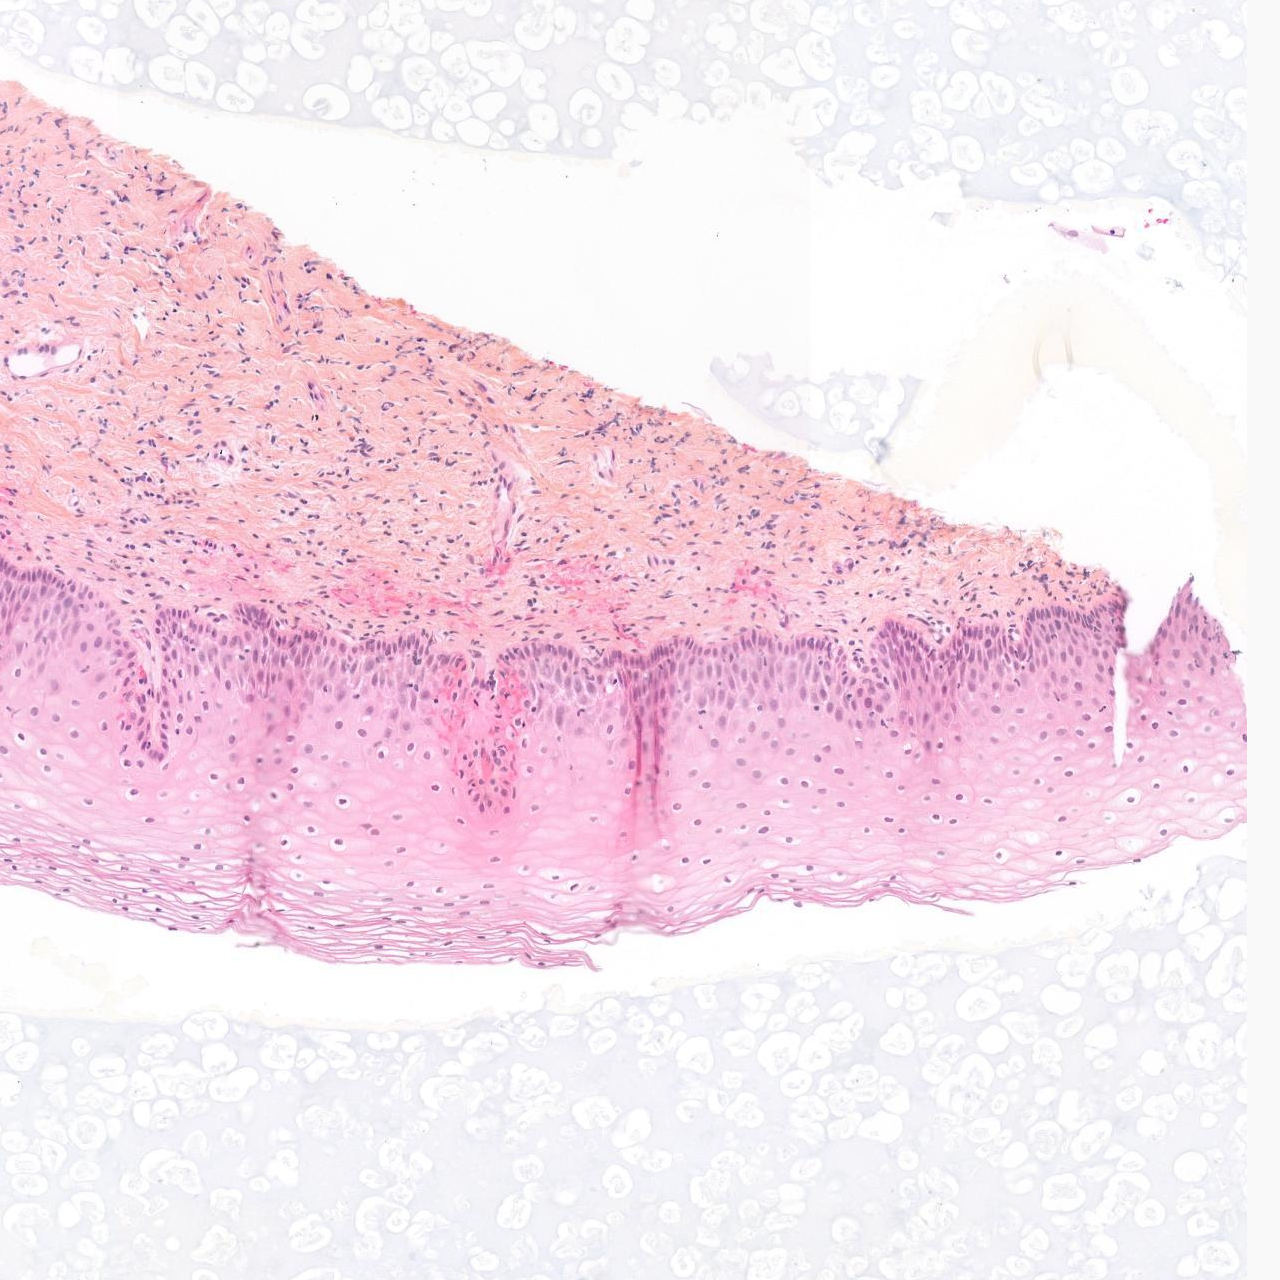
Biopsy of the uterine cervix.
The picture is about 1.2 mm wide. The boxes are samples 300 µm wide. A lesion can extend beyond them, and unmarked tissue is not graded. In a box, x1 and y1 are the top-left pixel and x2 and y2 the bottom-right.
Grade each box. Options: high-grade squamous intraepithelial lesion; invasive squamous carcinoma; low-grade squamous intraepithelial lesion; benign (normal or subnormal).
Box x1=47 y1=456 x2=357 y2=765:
Benign (normal or subnormal).
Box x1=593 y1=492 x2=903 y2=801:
Benign (normal or subnormal).